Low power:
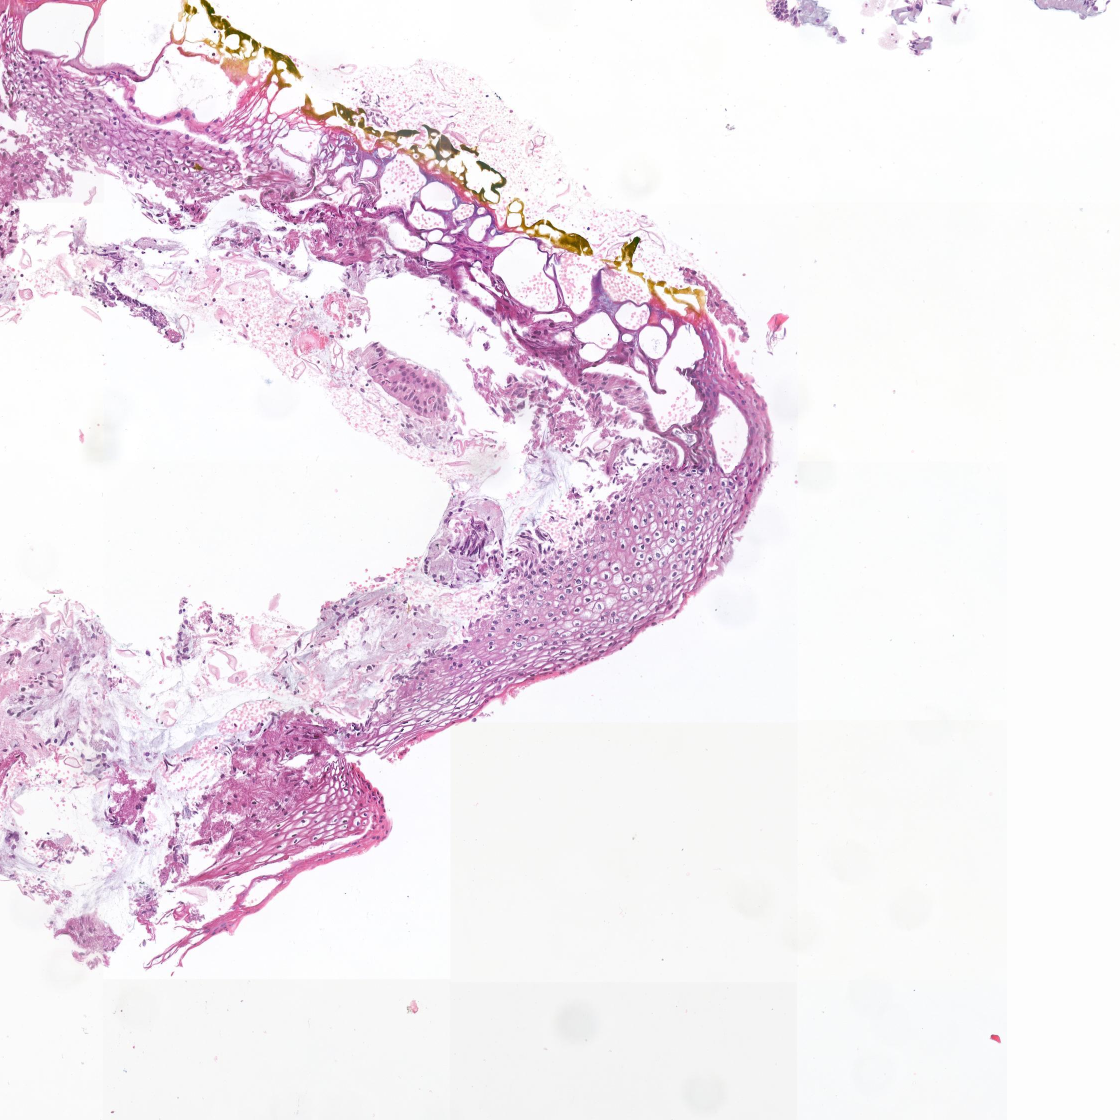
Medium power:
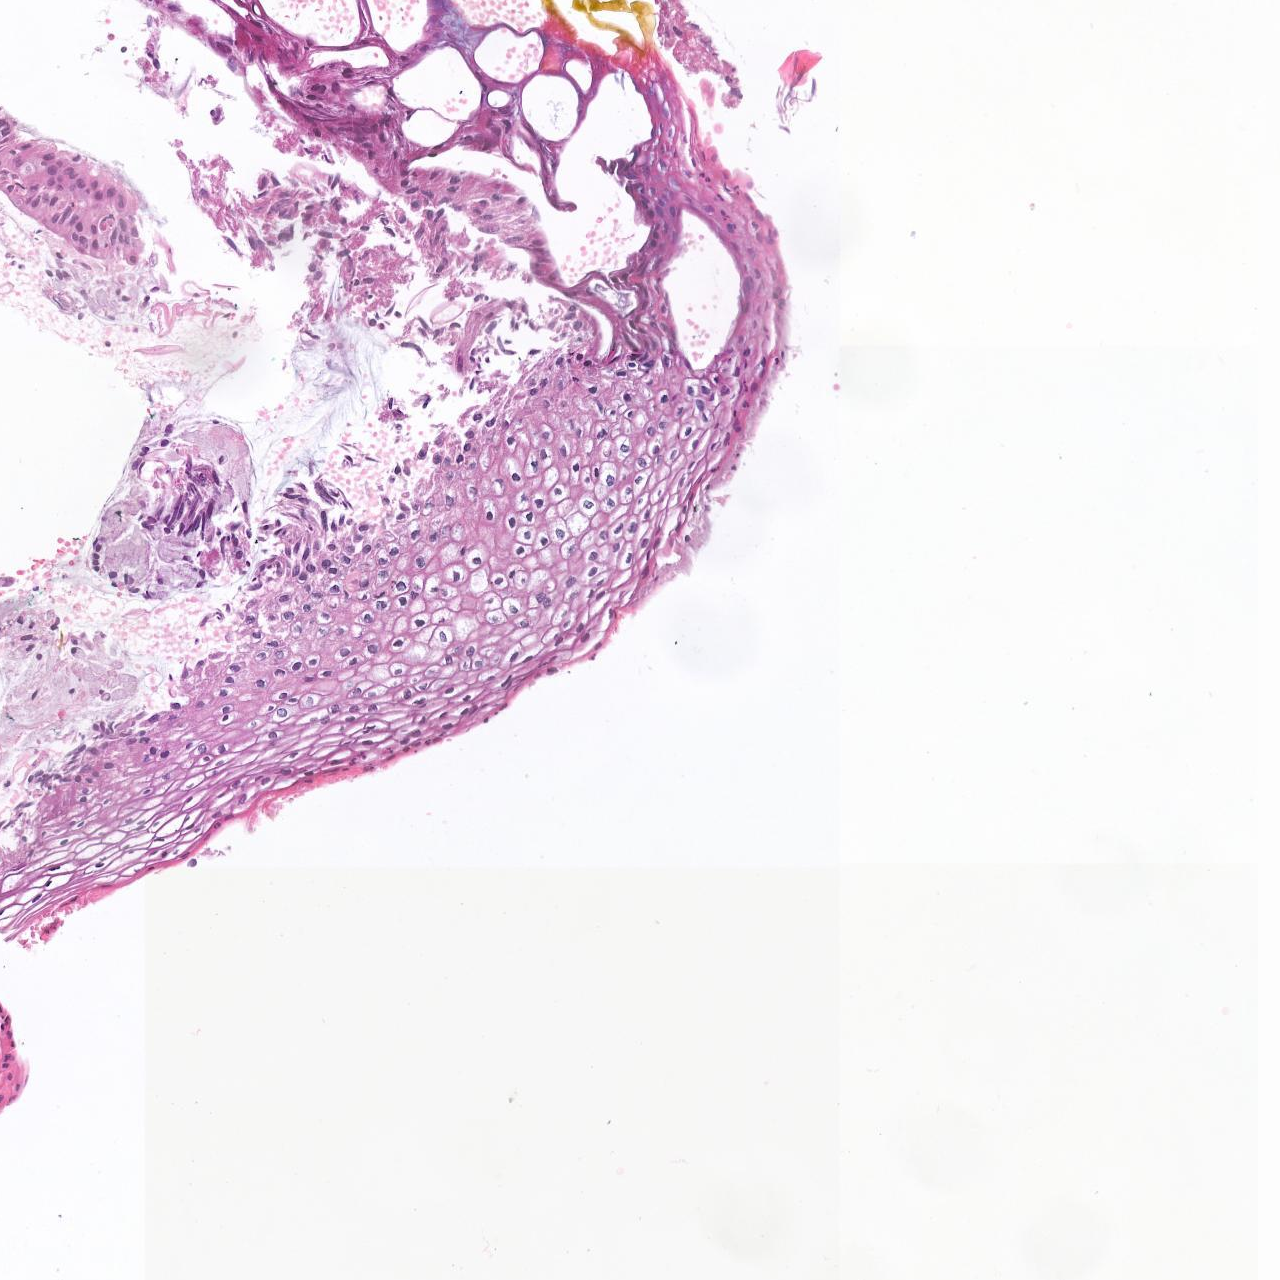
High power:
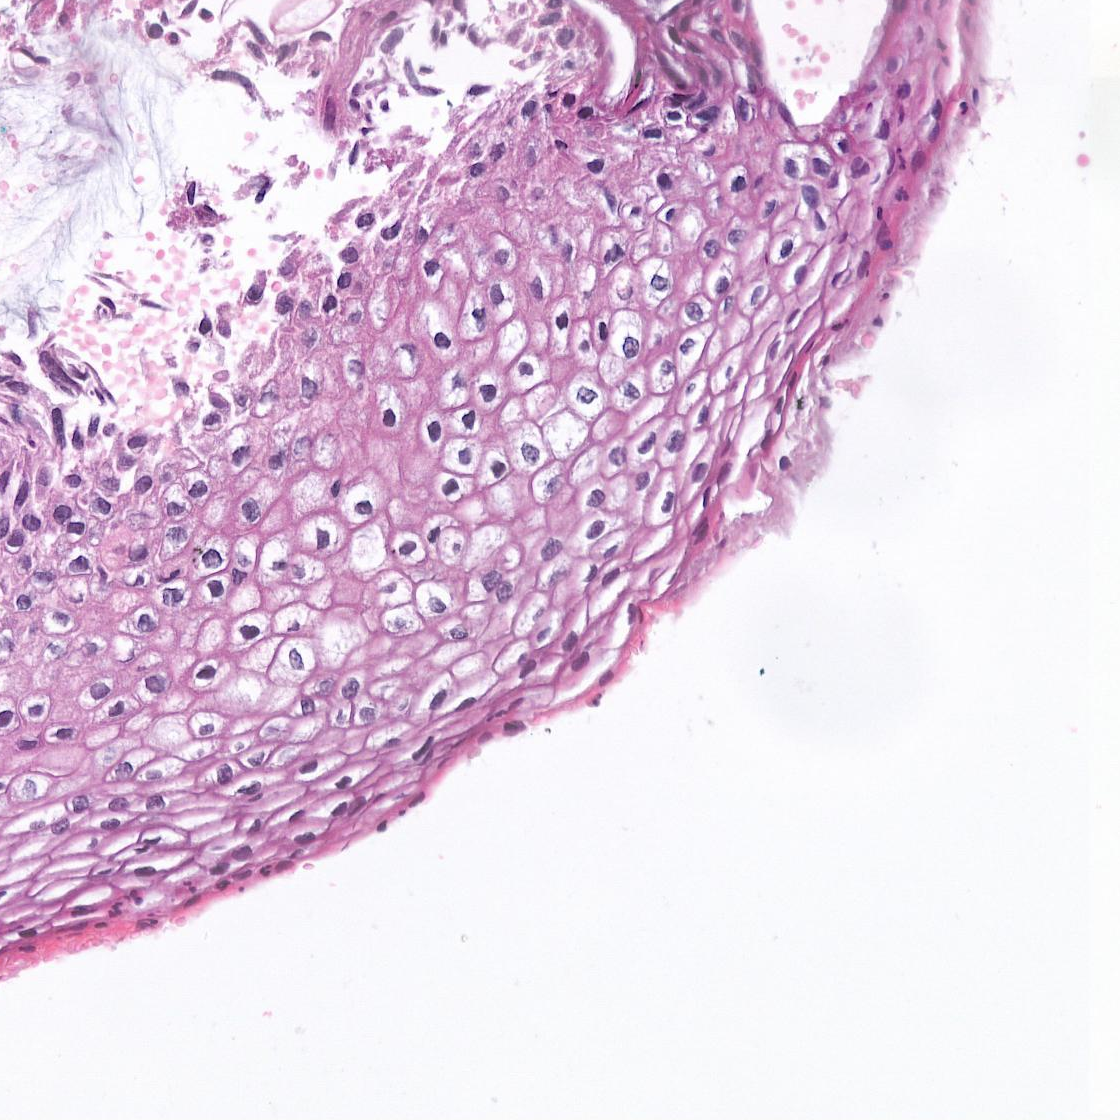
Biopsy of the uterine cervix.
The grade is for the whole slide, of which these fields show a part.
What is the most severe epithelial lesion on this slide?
Slide grade: benign.